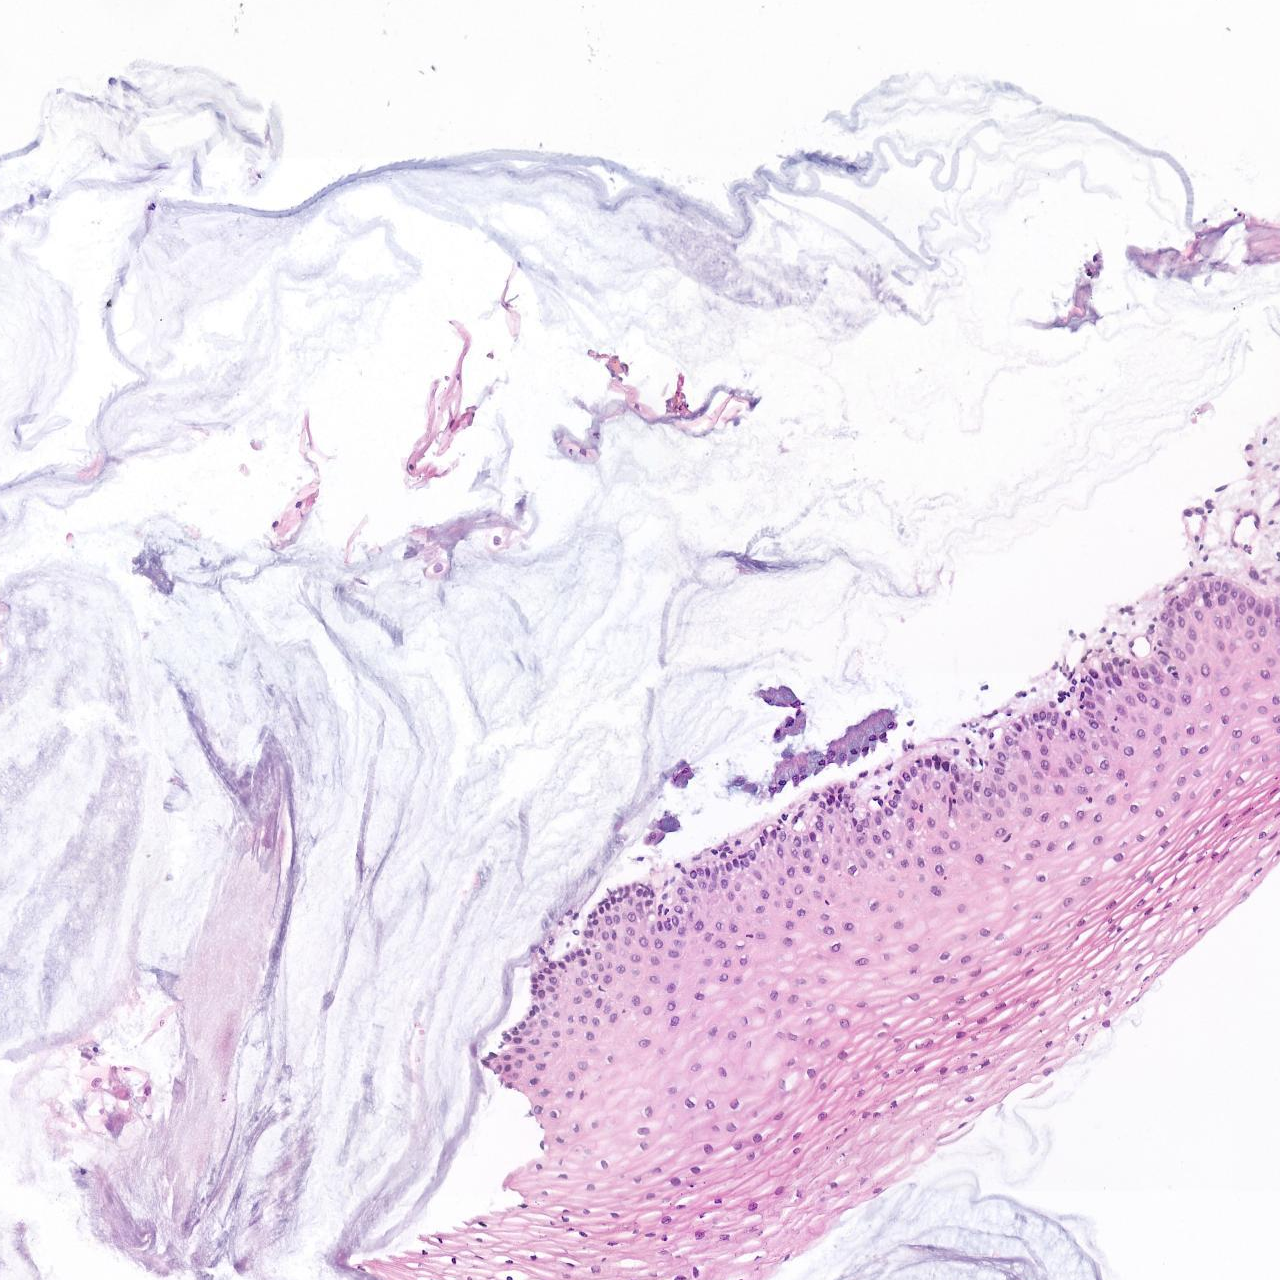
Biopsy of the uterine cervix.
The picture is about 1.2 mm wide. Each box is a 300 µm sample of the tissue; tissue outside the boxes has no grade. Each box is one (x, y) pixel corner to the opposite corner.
Benign (normal or subnormal): (915, 590) to (1224, 899); (508, 812) to (817, 1121)